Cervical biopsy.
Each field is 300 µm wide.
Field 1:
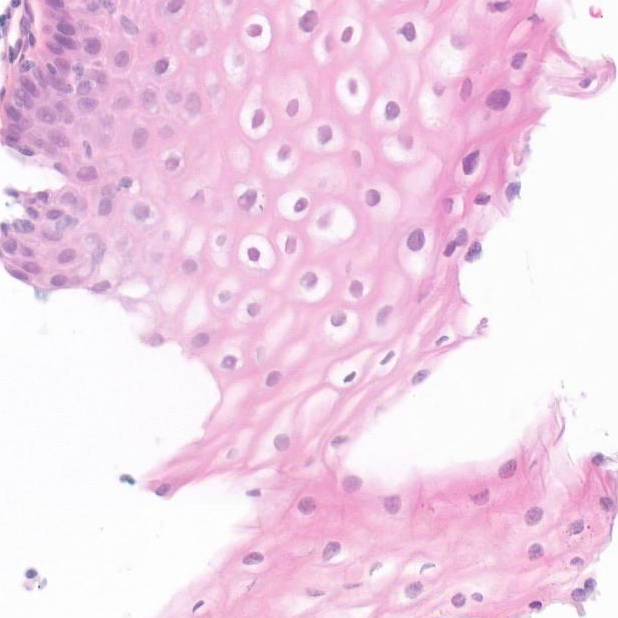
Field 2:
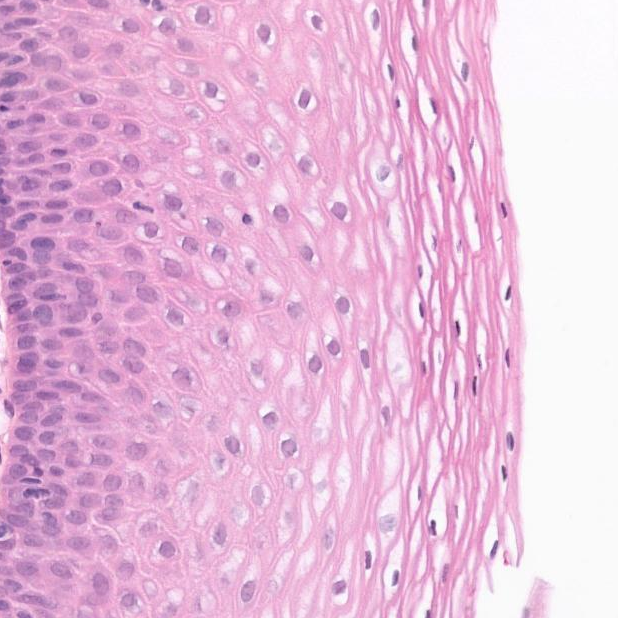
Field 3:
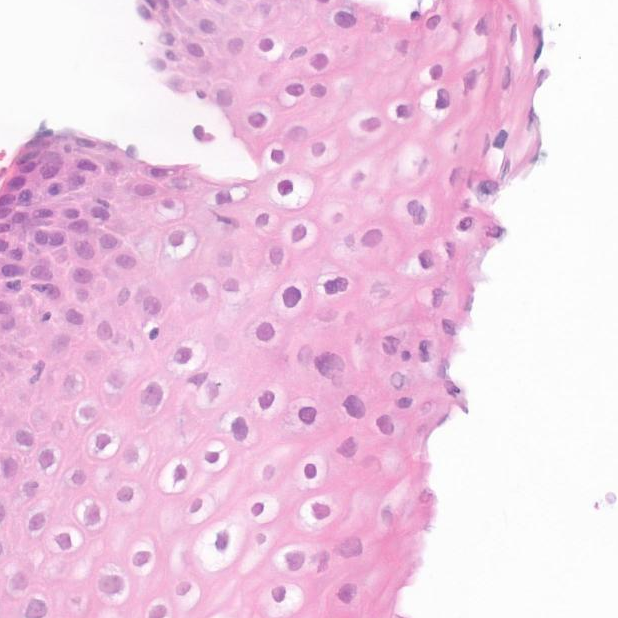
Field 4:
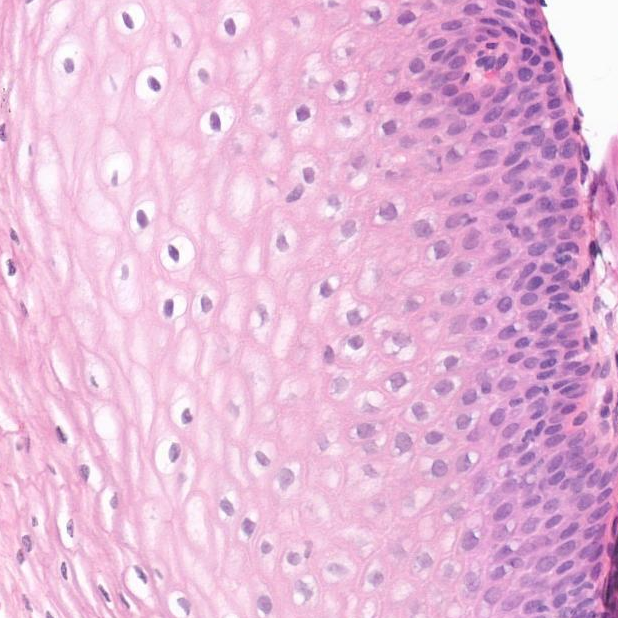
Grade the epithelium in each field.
Field 1: low-grade squamous intraepithelial lesion.
Field 2: benign.
Field 3: low-grade squamous intraepithelial lesion.
Field 4: benign.